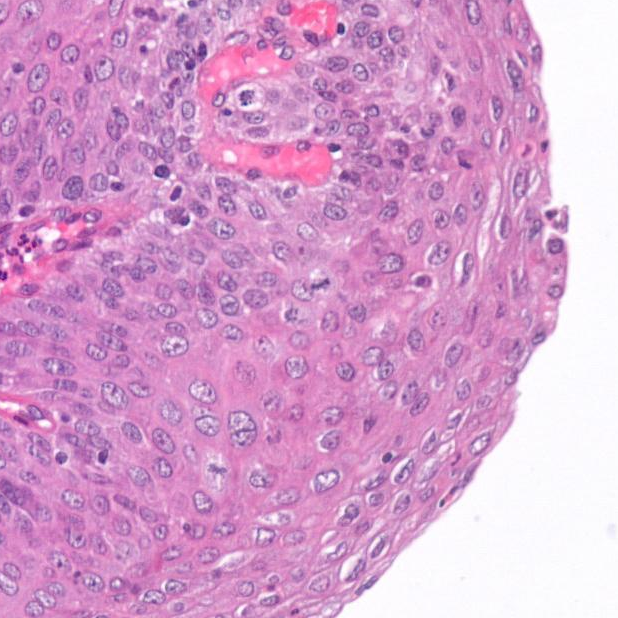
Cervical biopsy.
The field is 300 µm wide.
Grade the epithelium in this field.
HSIL (high-grade squamous intraepithelial lesion).